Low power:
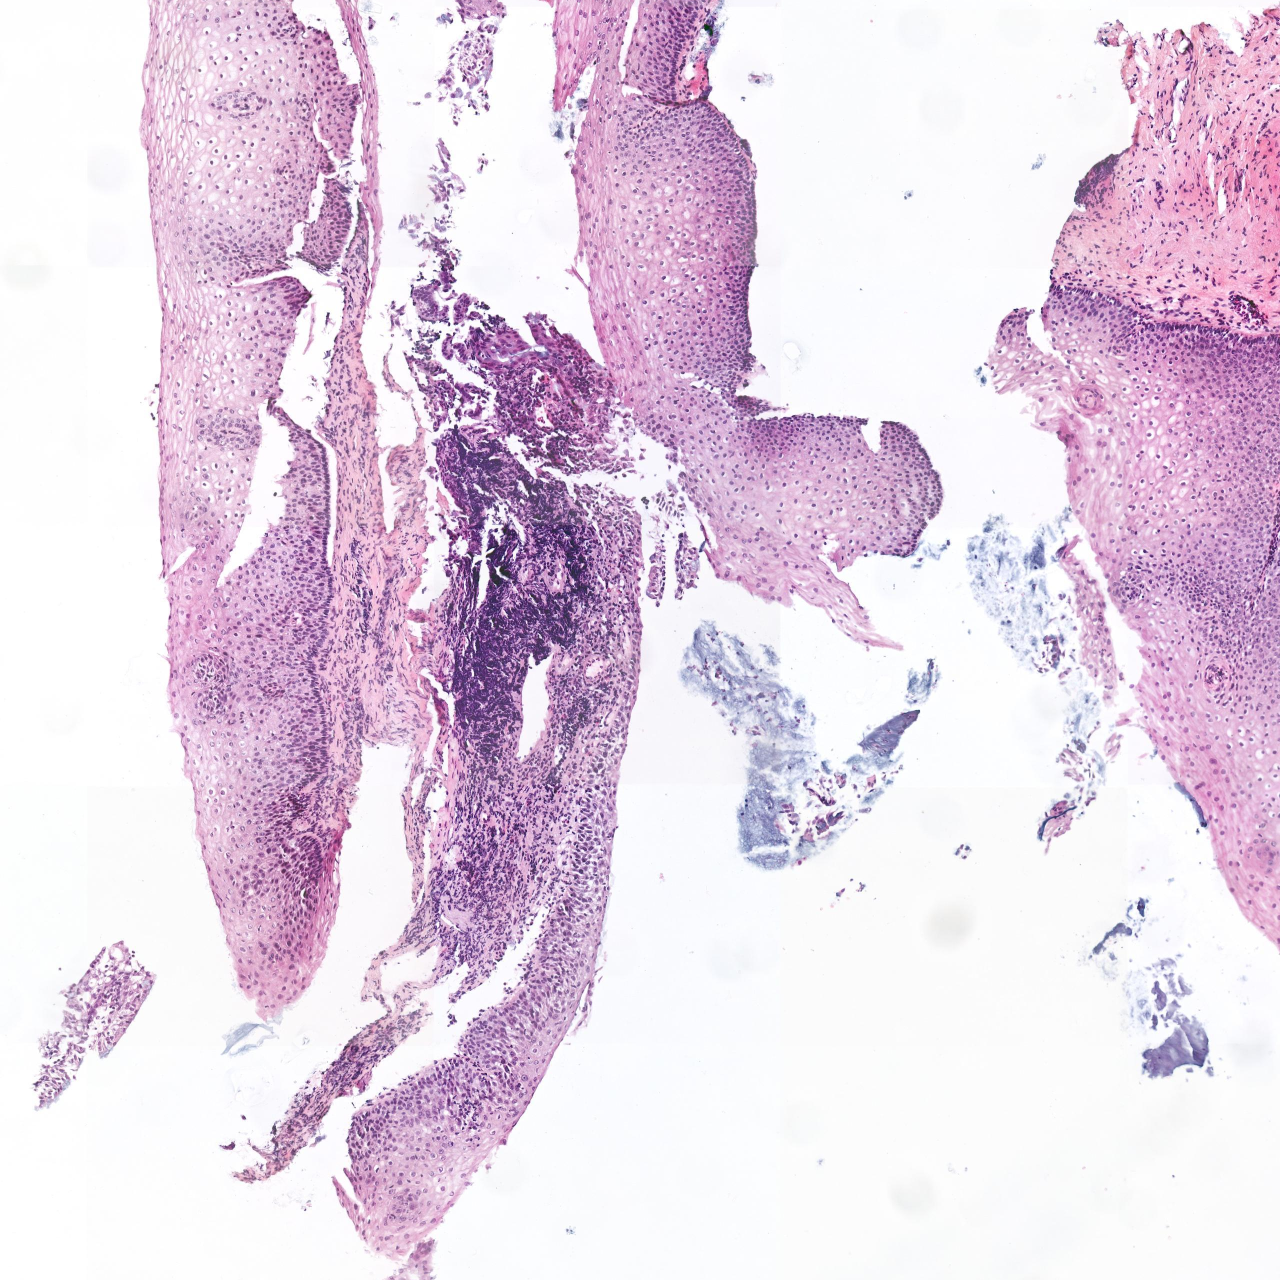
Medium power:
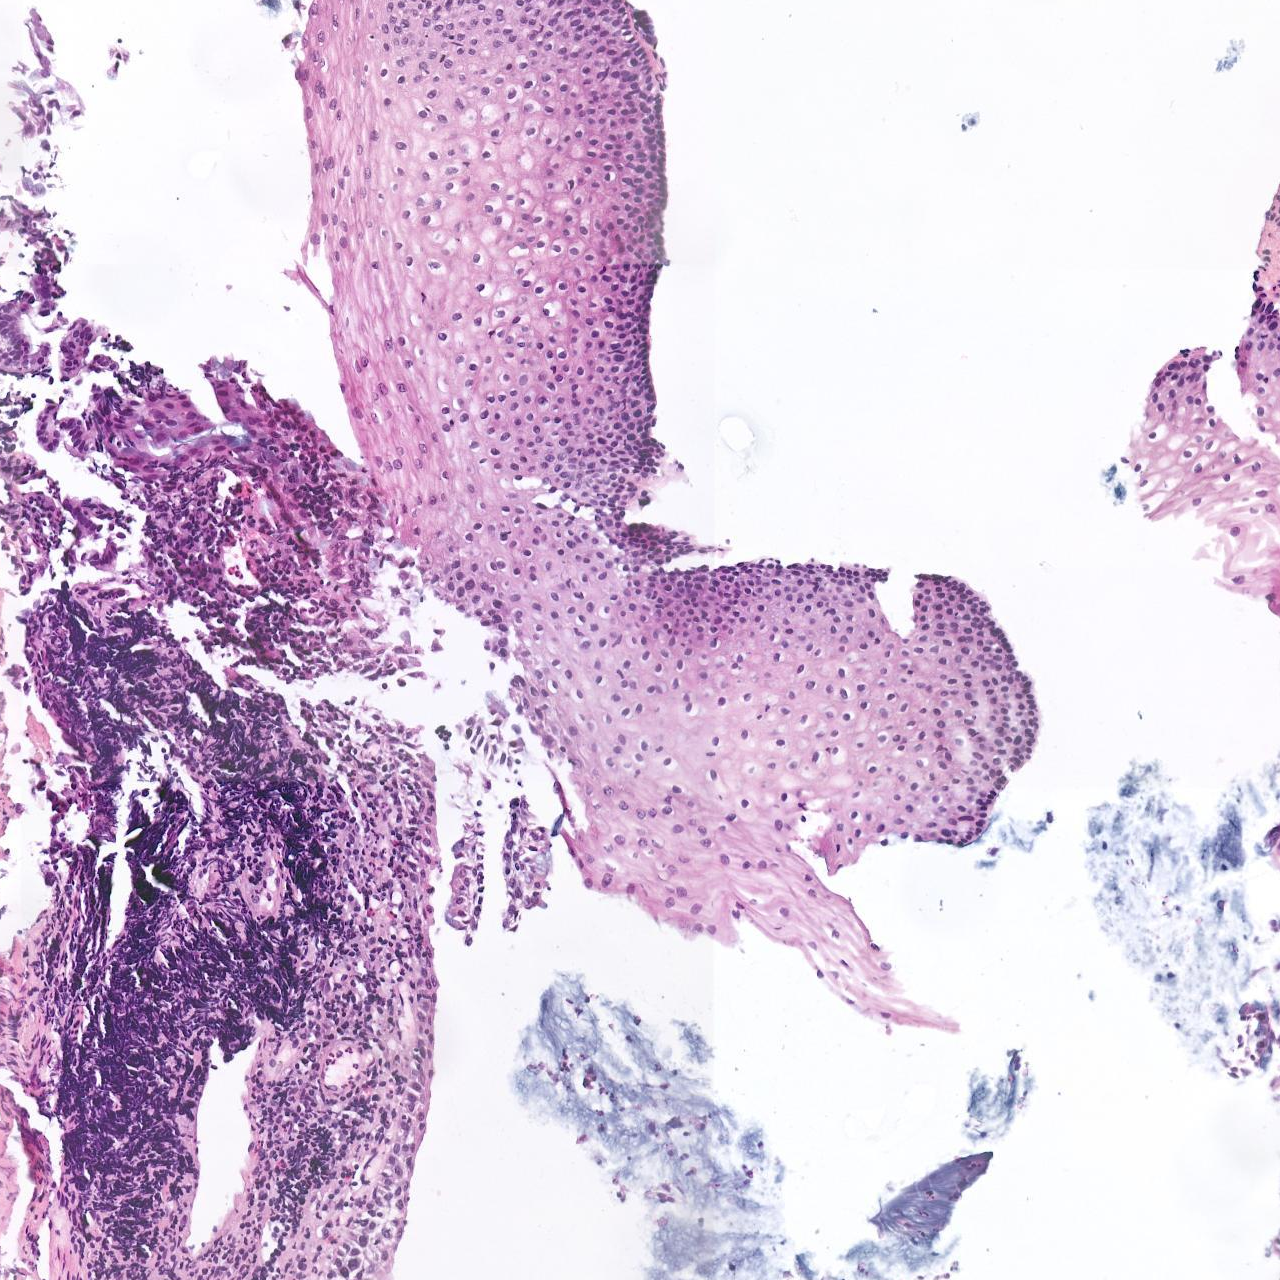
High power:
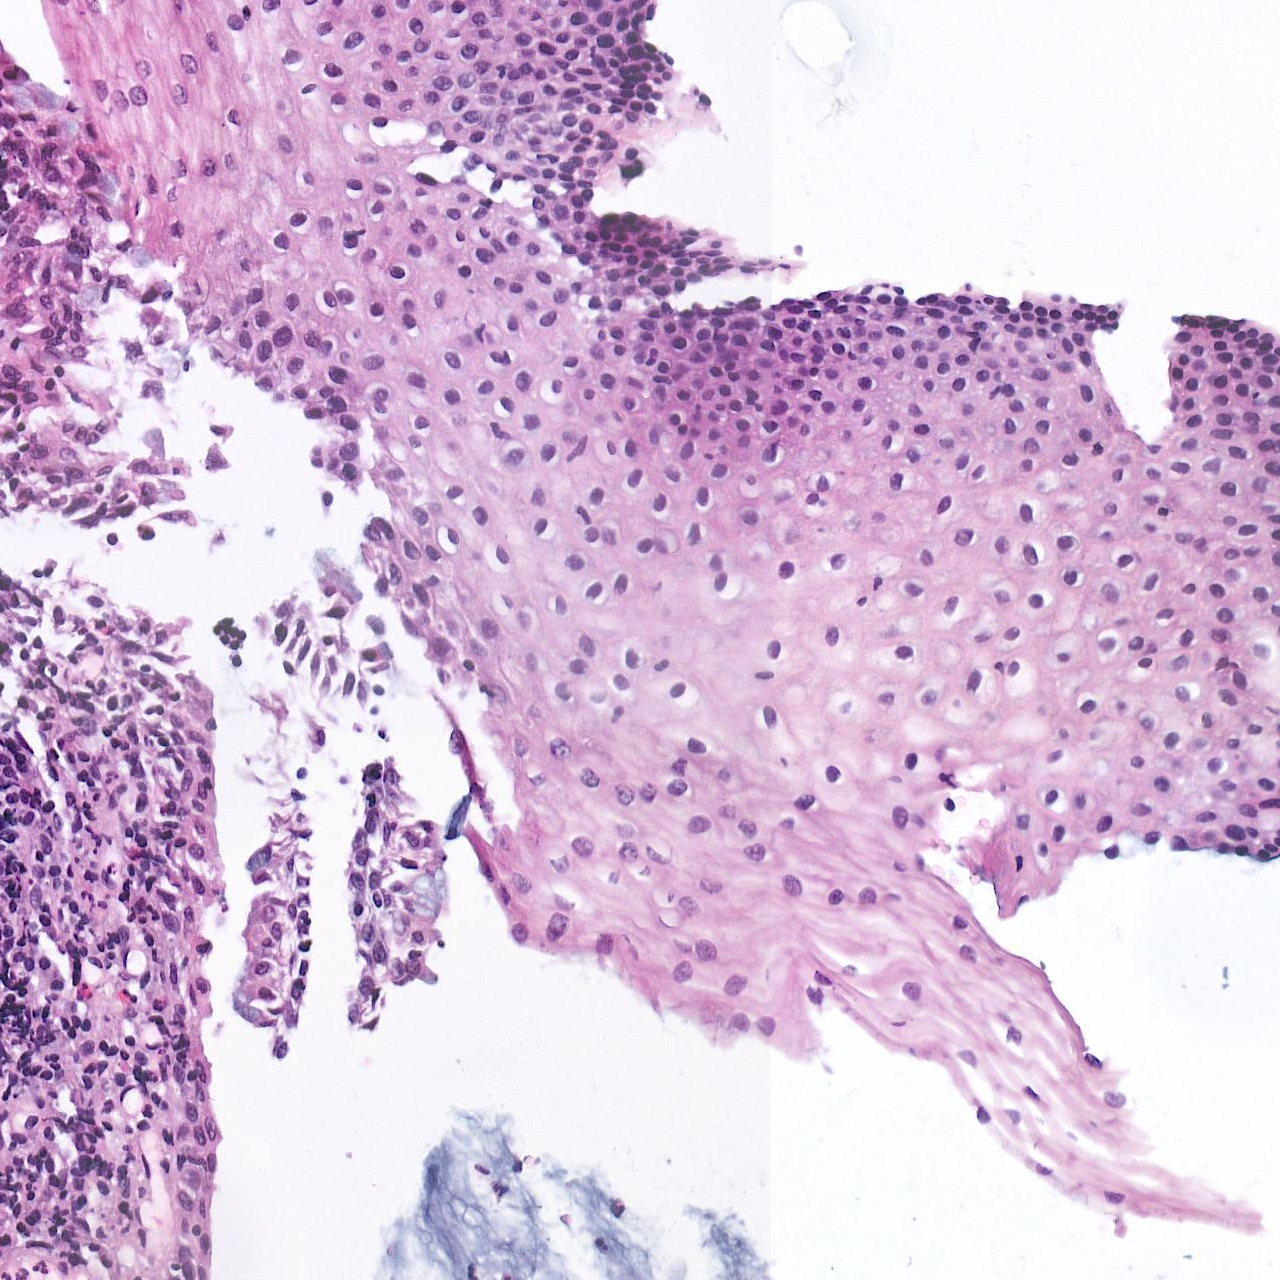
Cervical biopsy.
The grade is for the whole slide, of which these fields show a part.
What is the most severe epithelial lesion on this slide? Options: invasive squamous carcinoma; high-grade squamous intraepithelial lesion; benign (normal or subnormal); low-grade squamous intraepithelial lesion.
Benign (normal or subnormal).